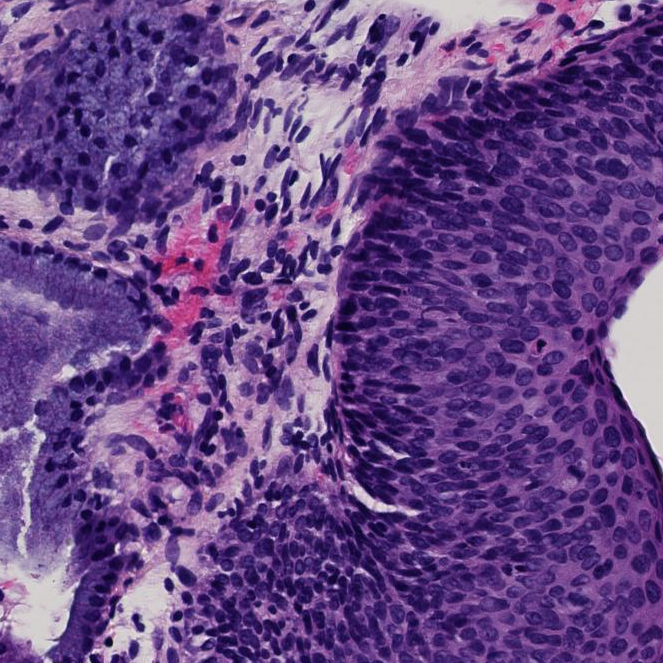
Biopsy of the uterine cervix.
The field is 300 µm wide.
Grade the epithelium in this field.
High-grade squamous intraepithelial lesion.